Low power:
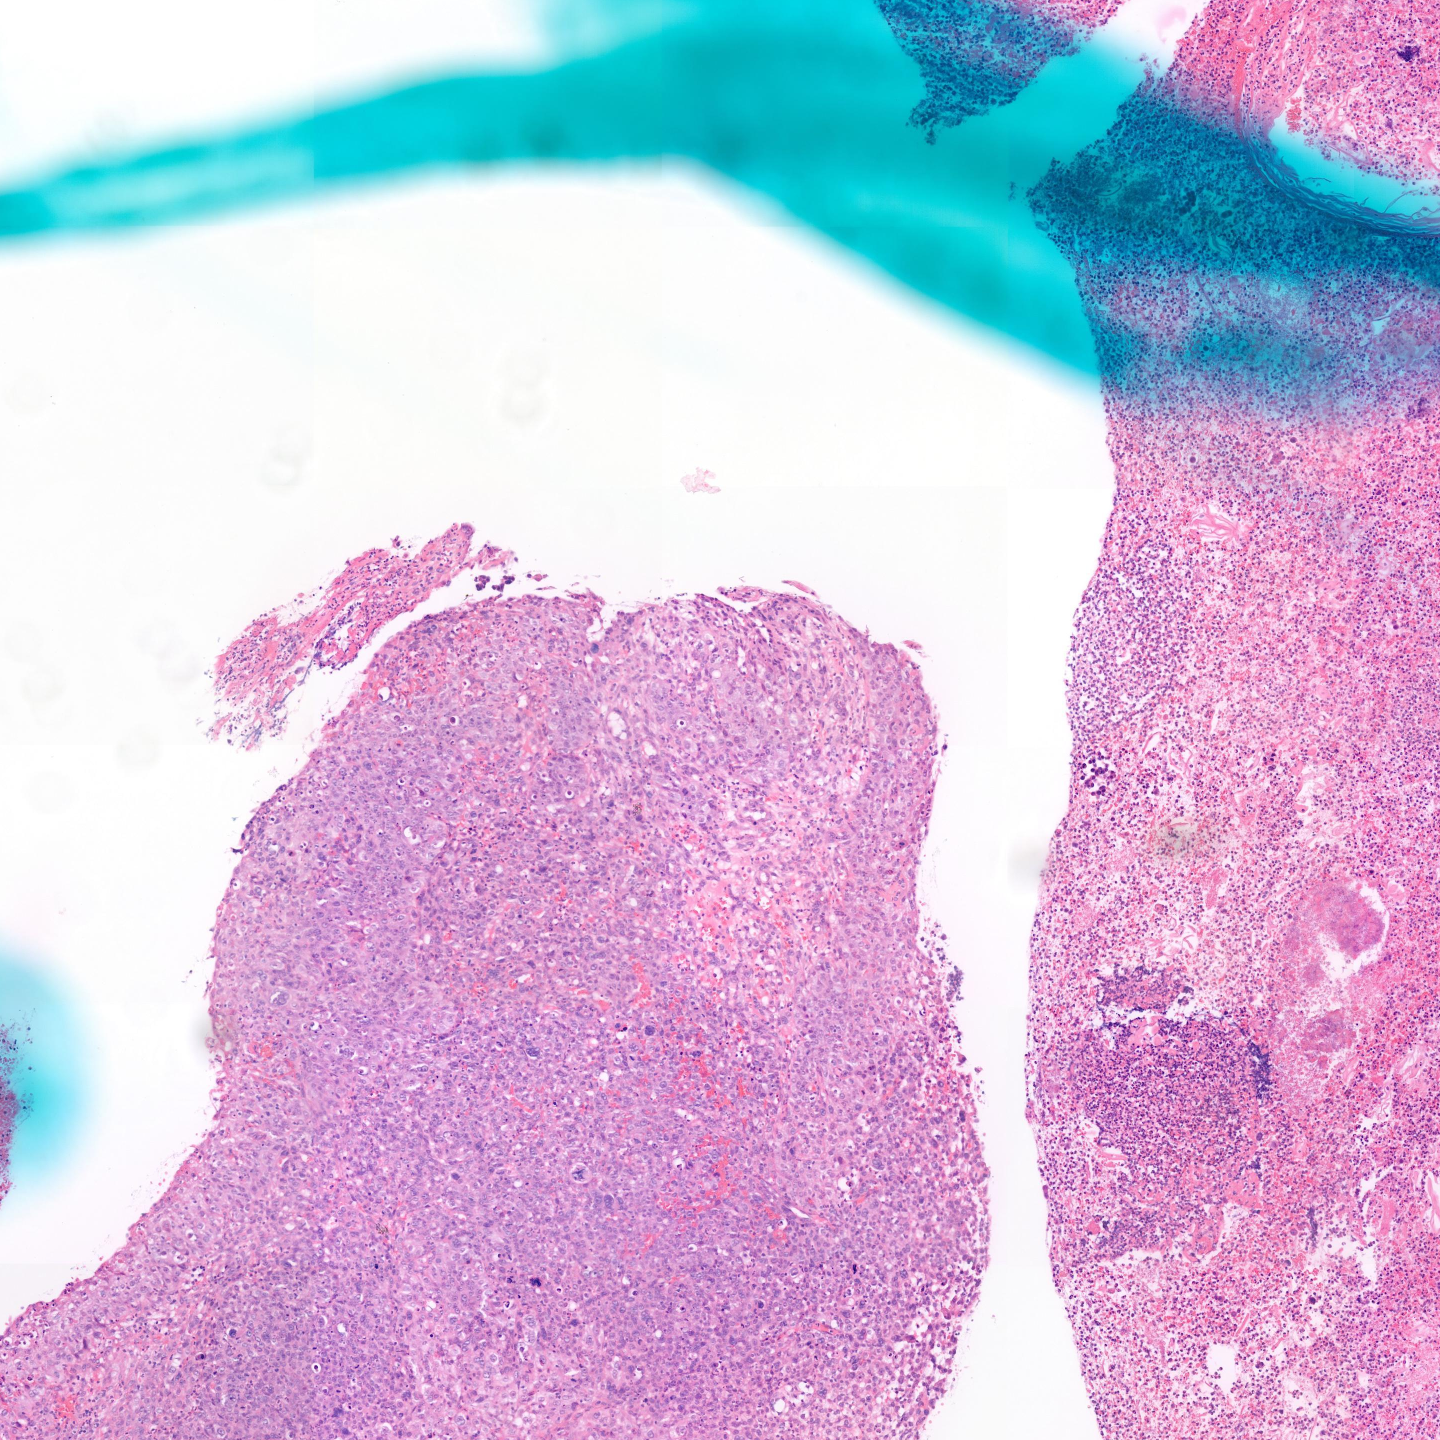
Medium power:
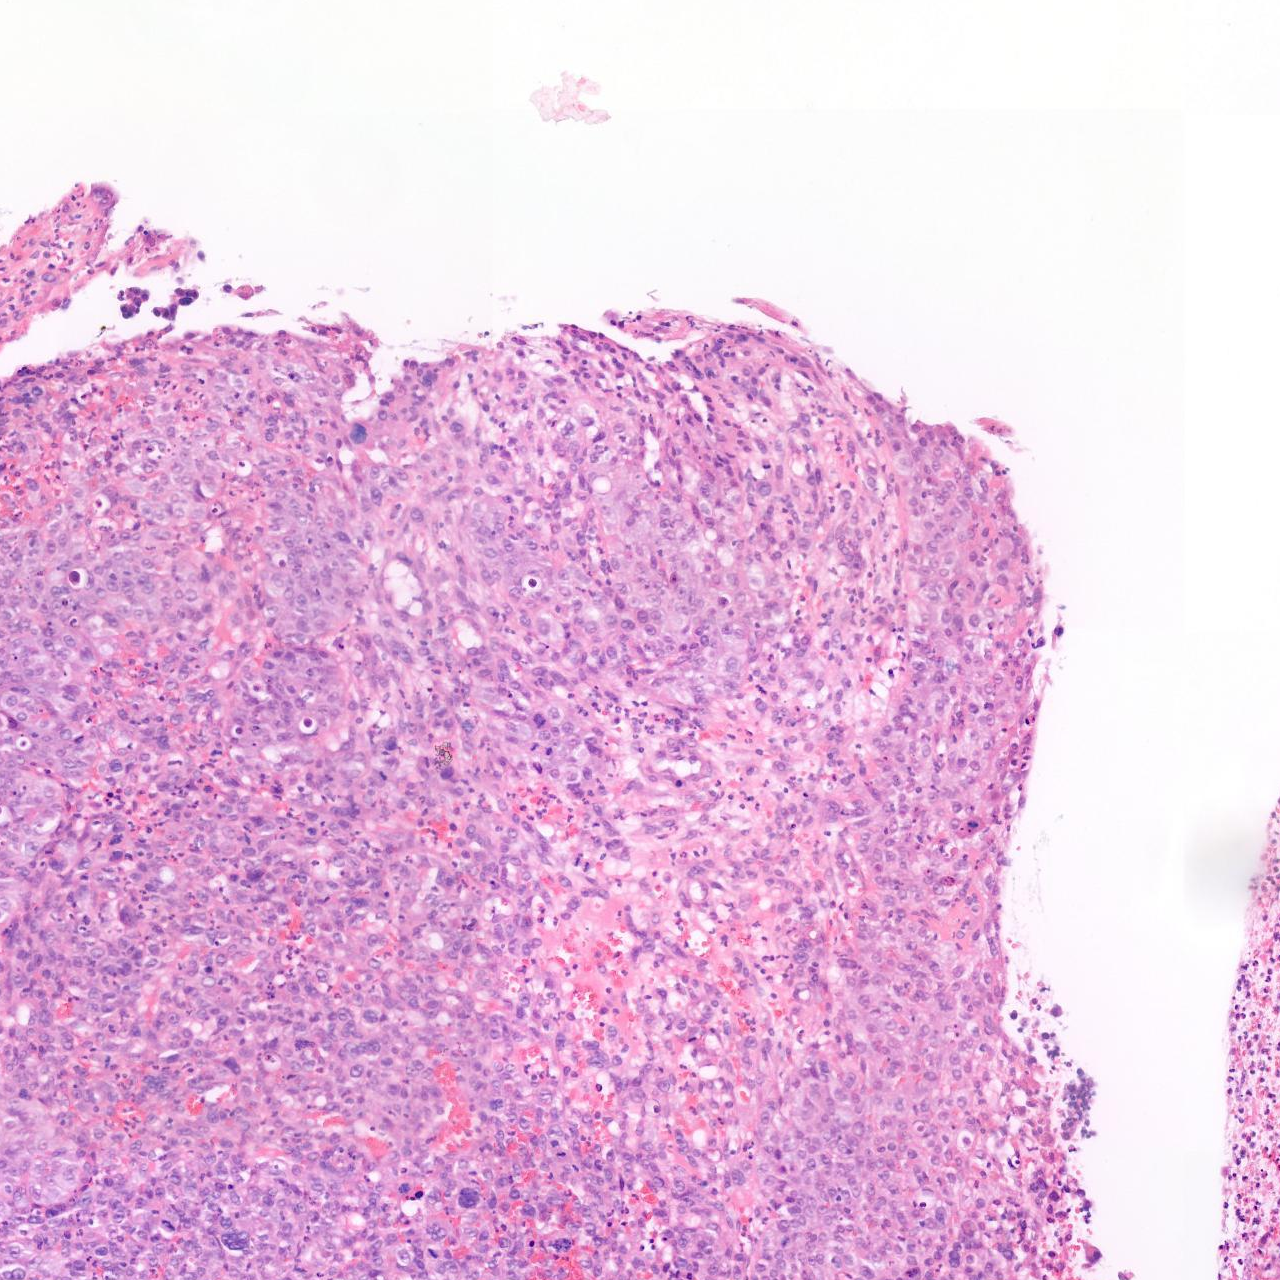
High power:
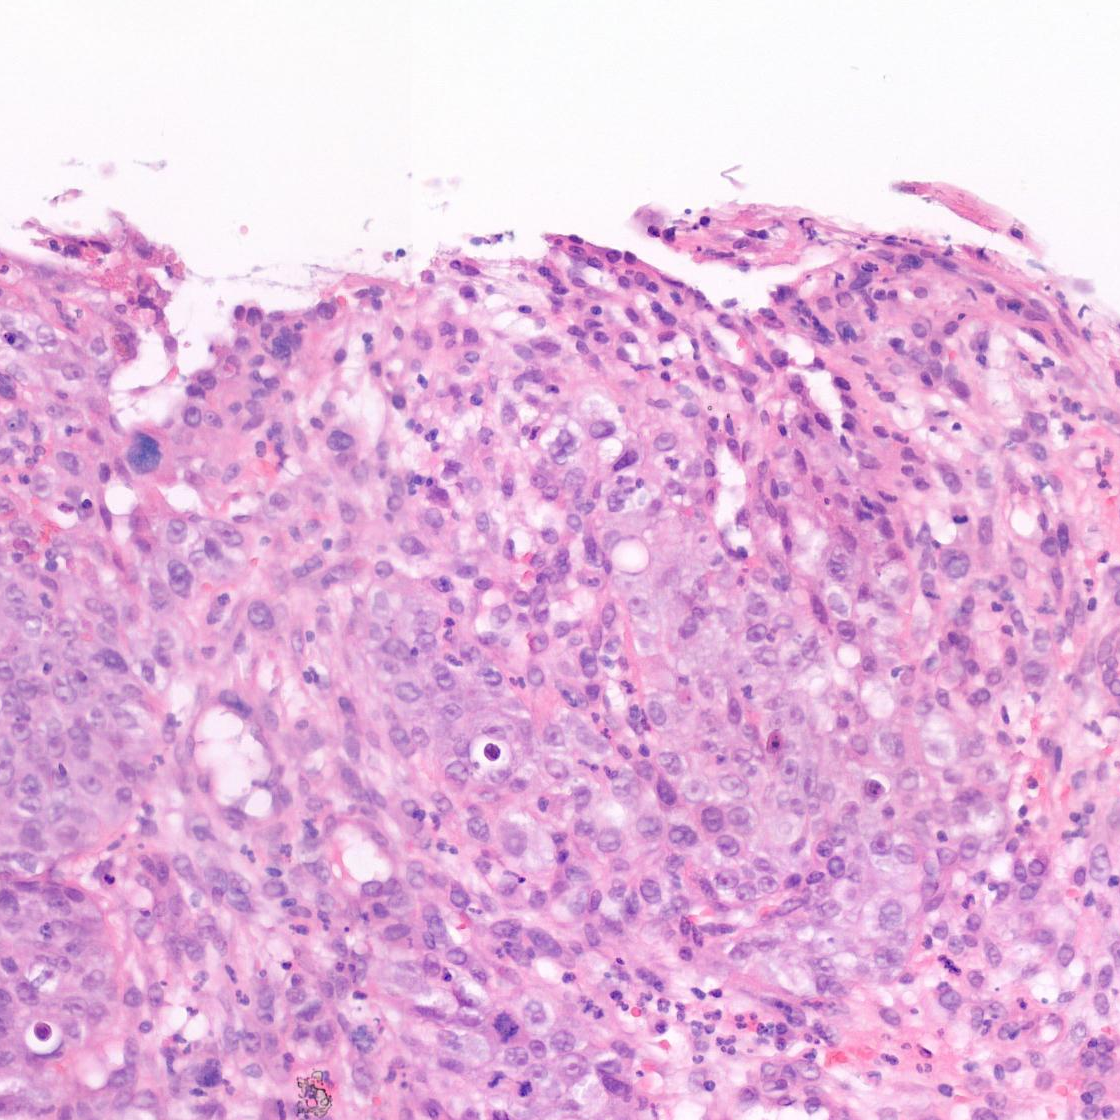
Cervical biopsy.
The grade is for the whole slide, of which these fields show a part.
Slide grade: invasive cancer (squamous carcinoma).